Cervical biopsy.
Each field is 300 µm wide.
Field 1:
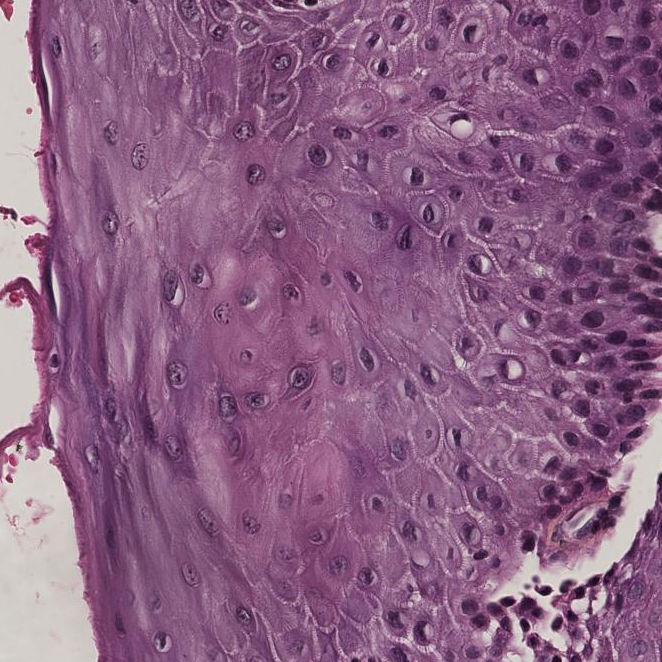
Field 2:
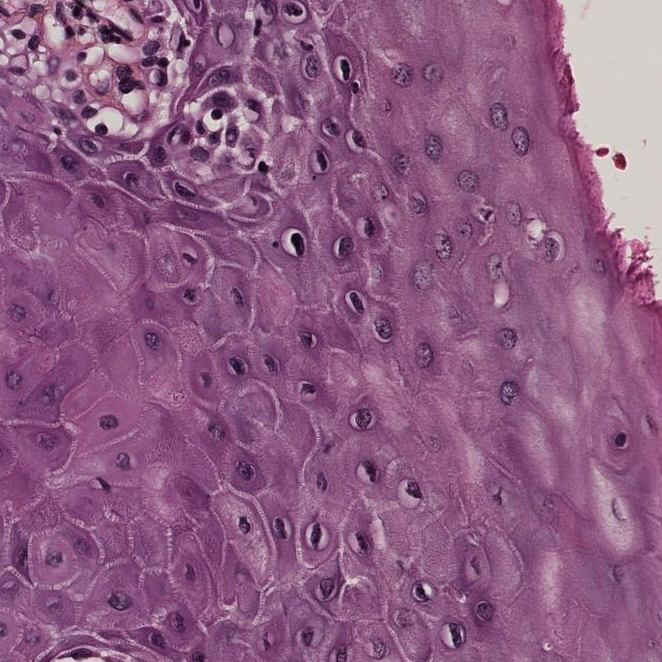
Field 1: benign (normal or subnormal).
Field 2: benign (normal or subnormal).